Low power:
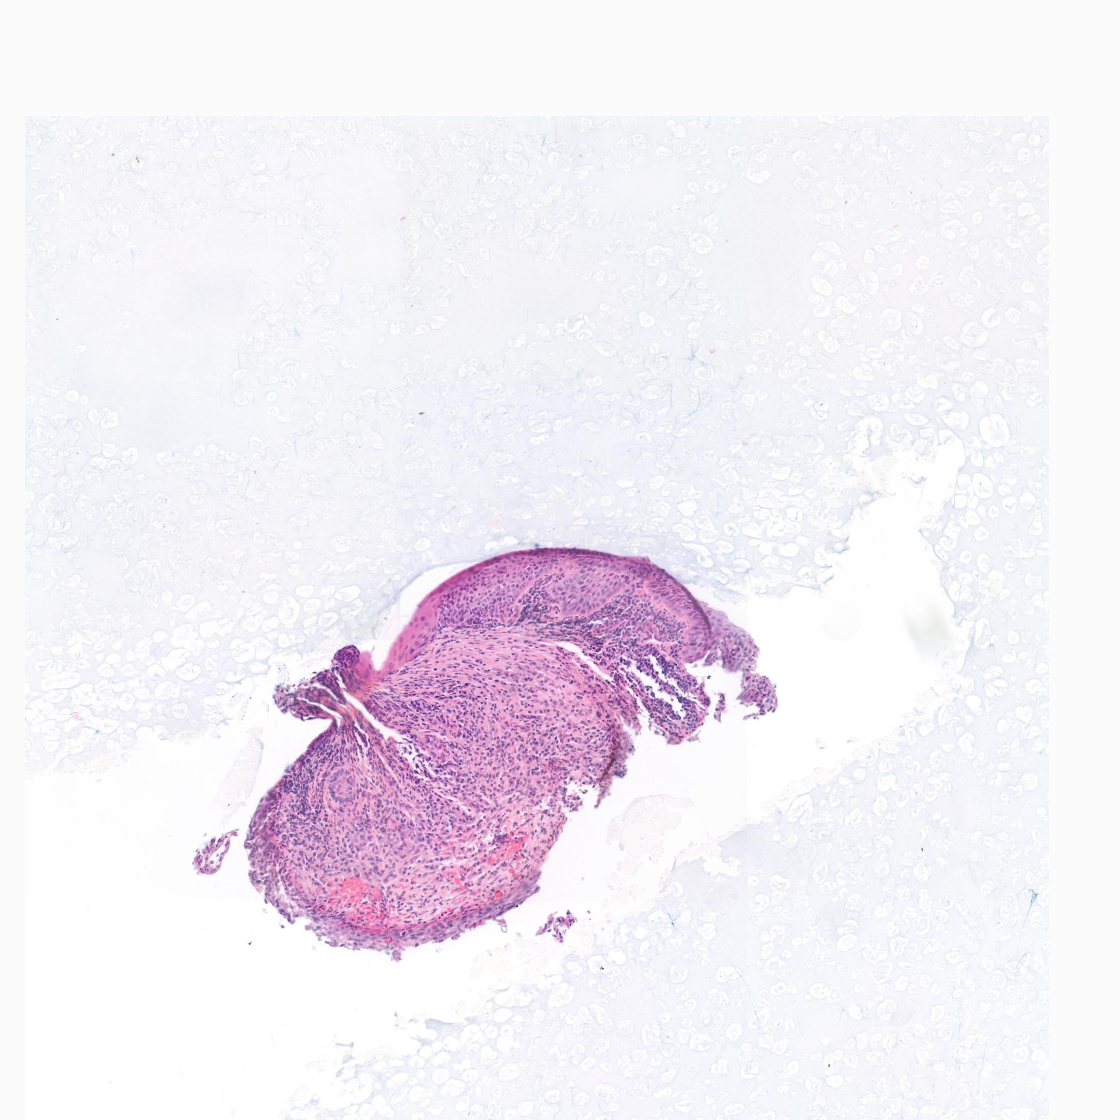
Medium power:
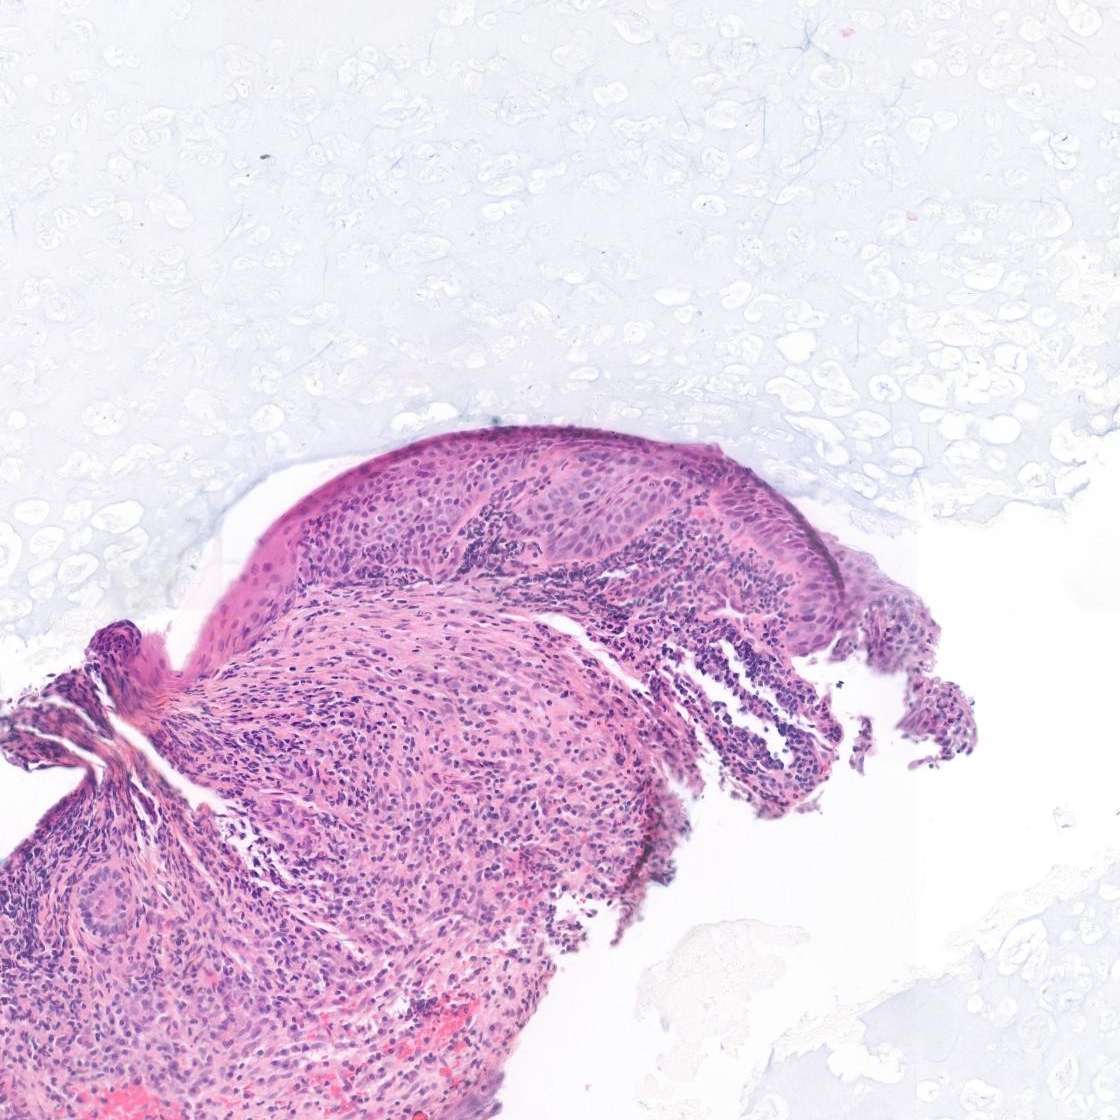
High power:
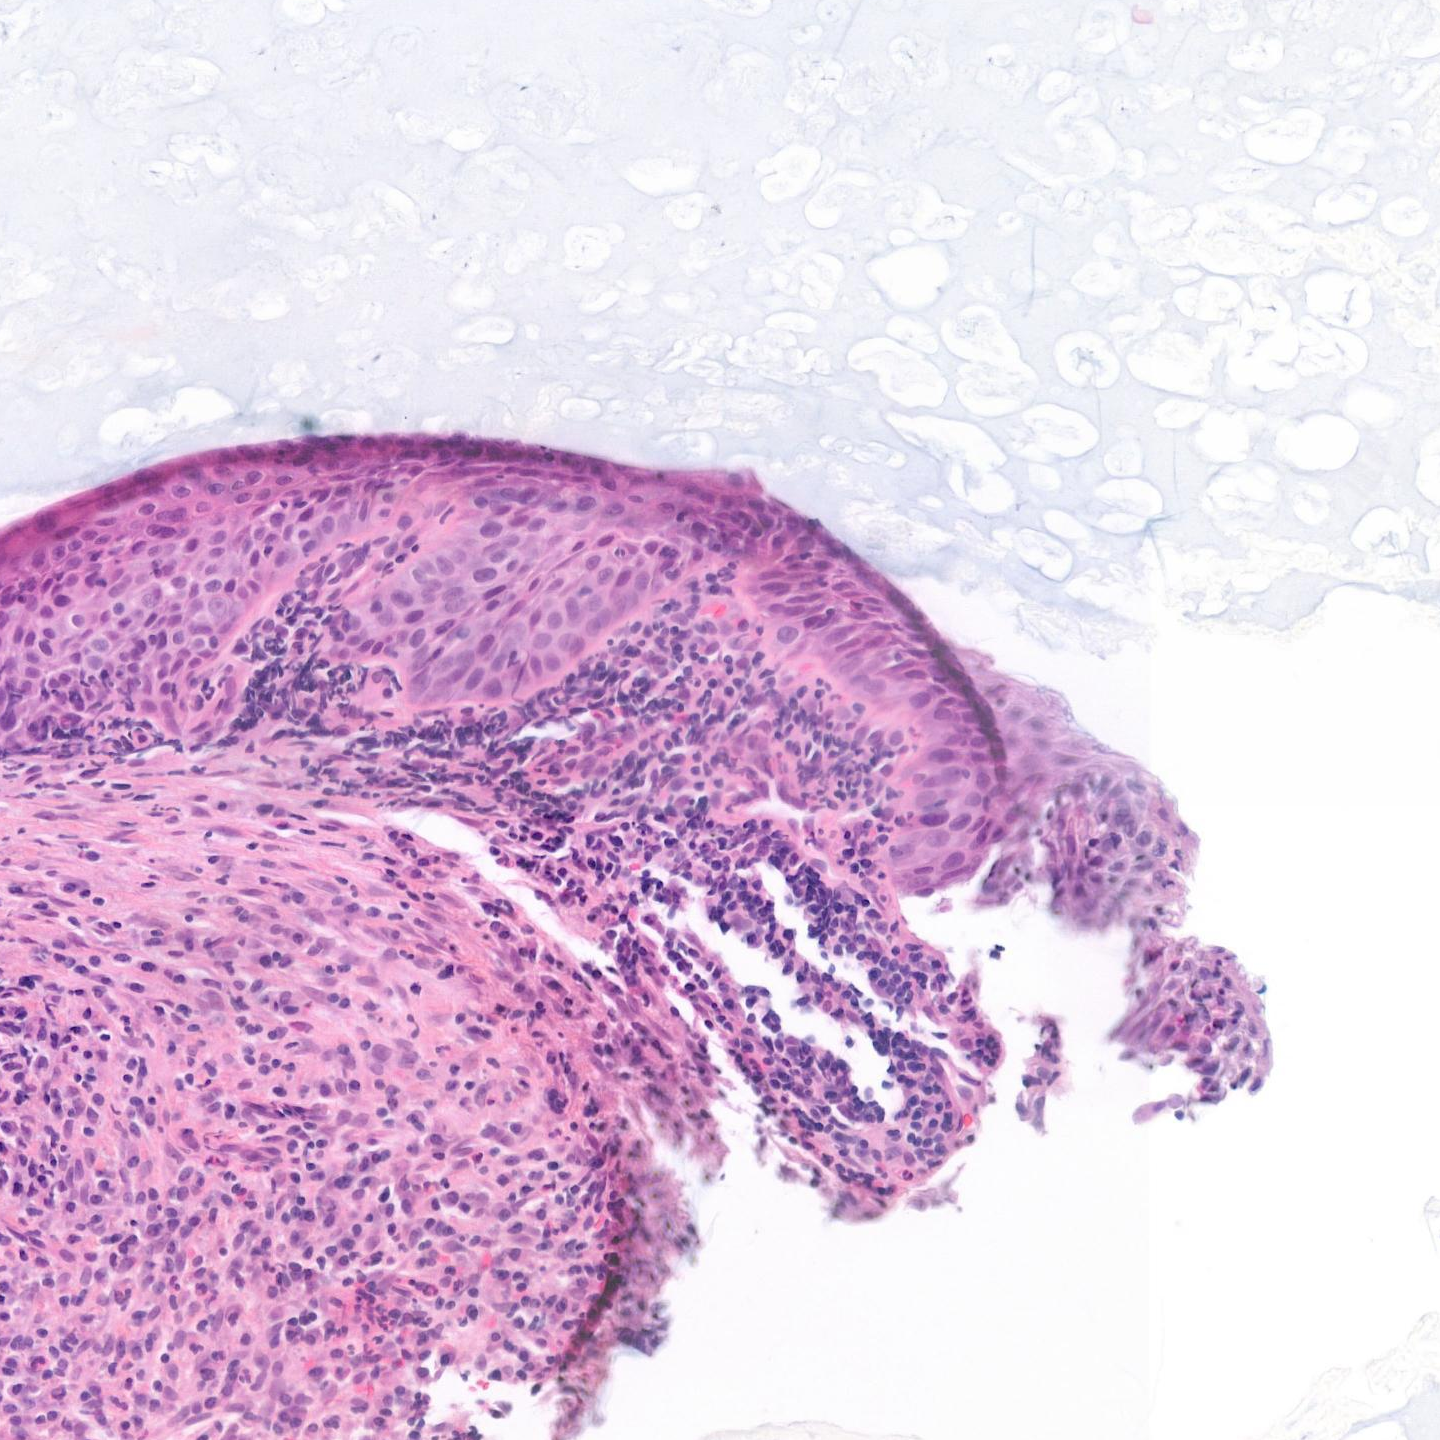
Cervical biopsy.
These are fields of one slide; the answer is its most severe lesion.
High-grade squamous intraepithelial lesion.